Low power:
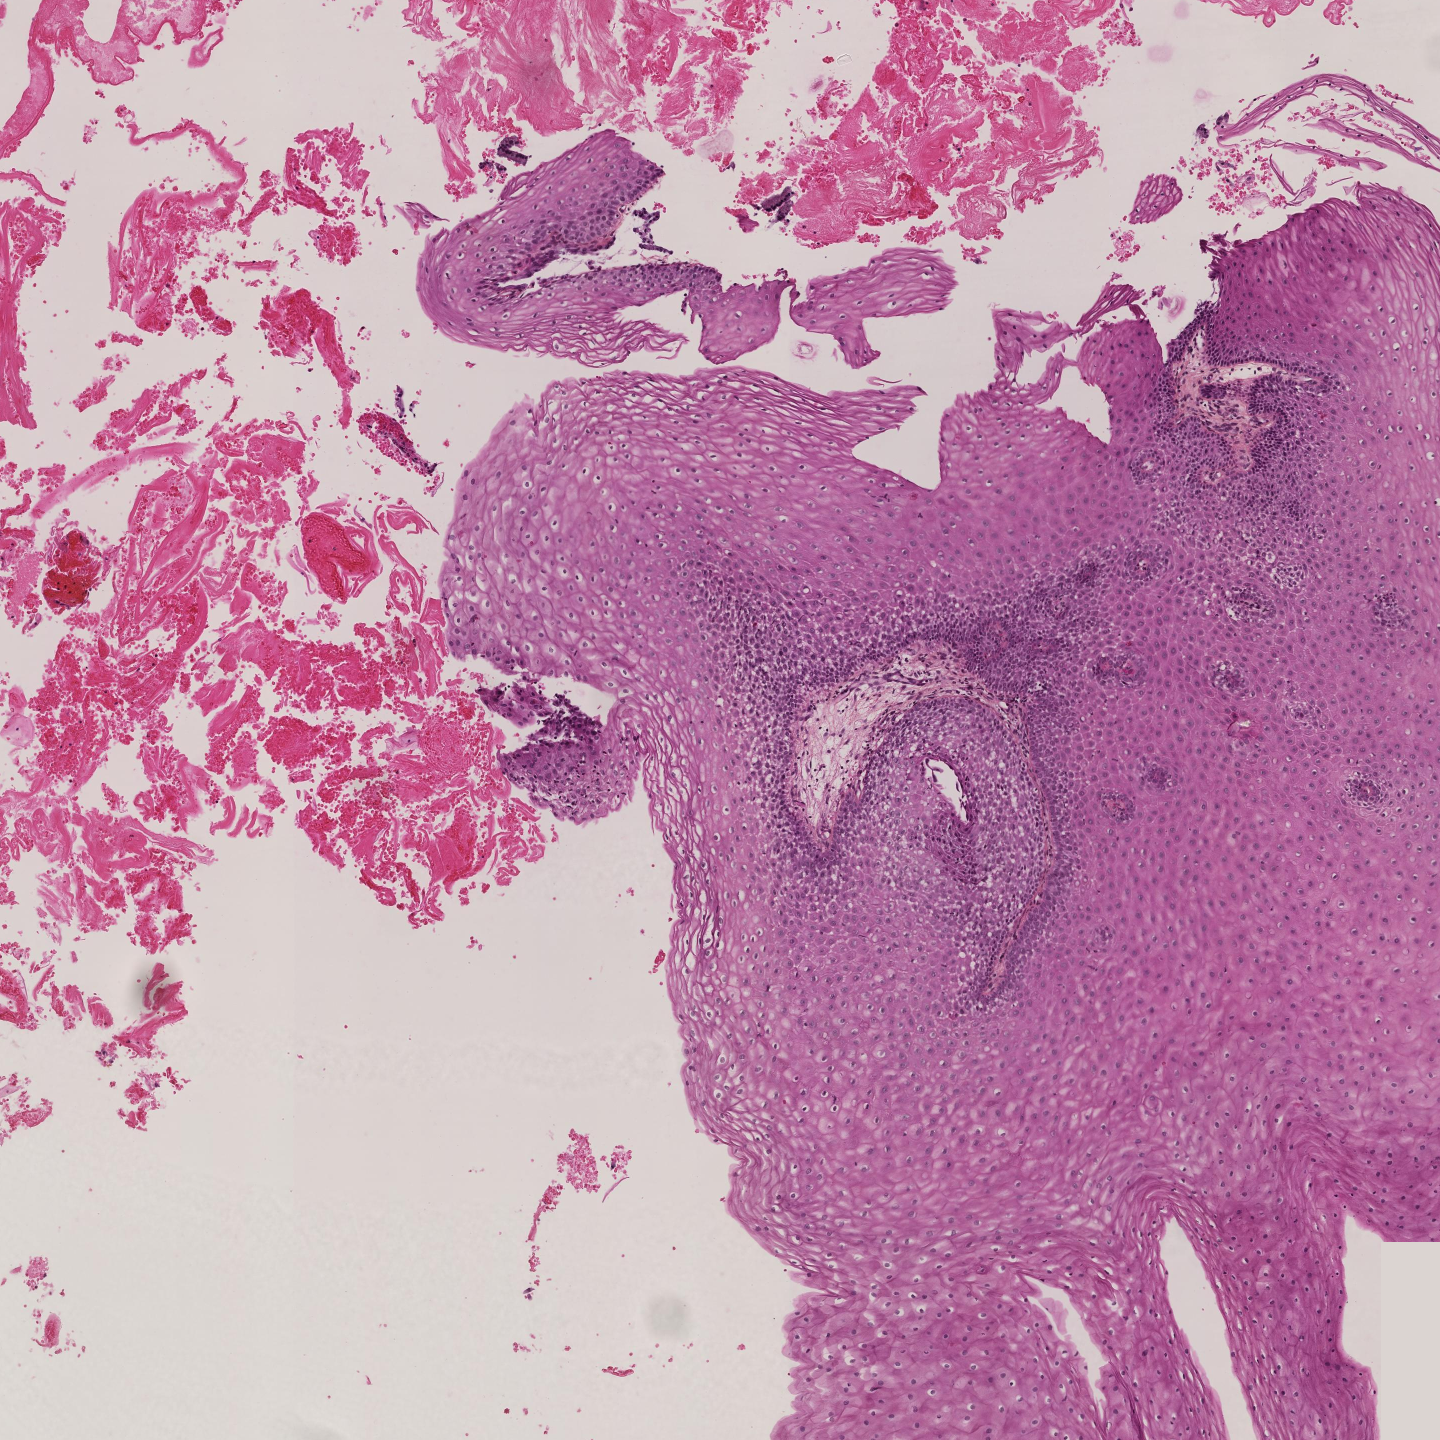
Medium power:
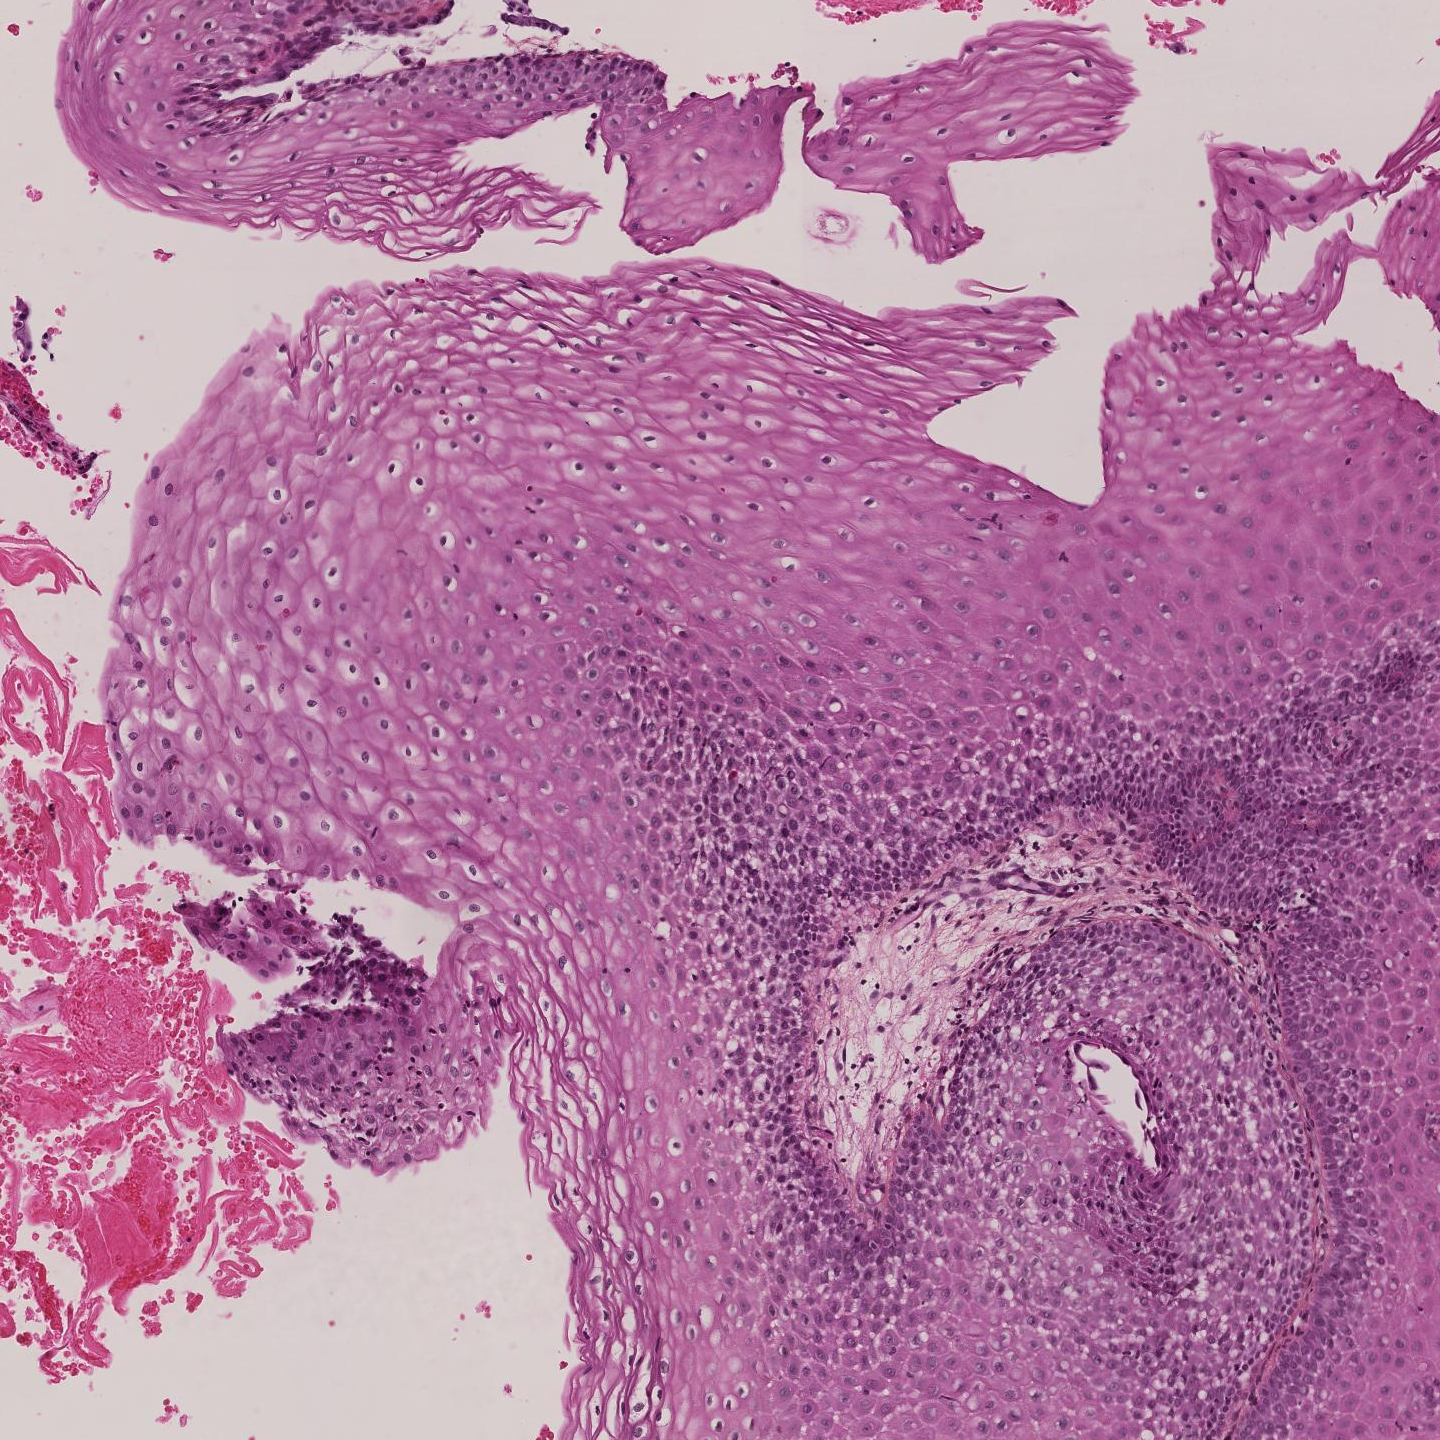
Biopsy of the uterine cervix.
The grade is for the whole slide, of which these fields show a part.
Slide grade: benign (normal or subnormal).